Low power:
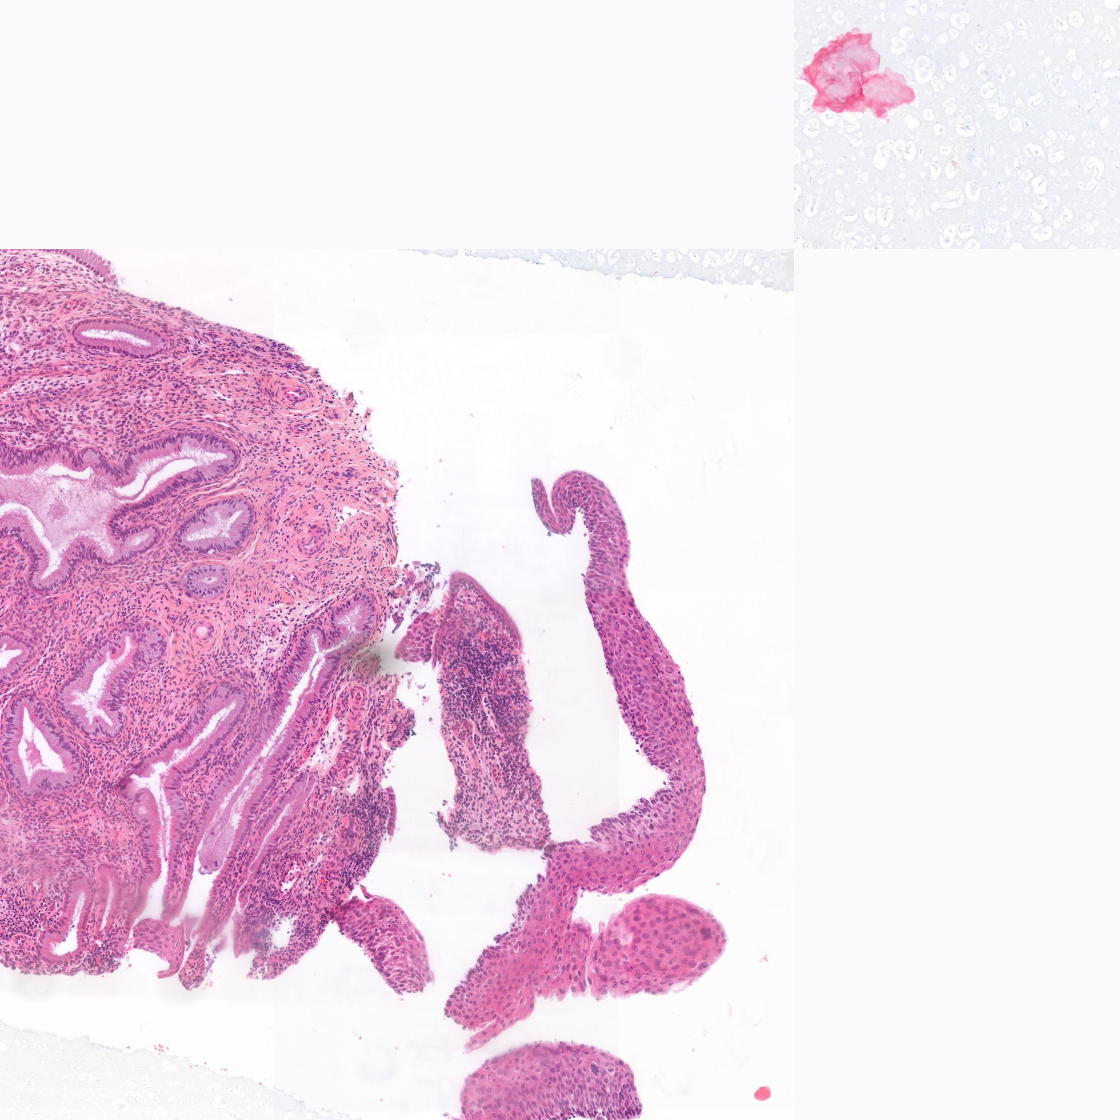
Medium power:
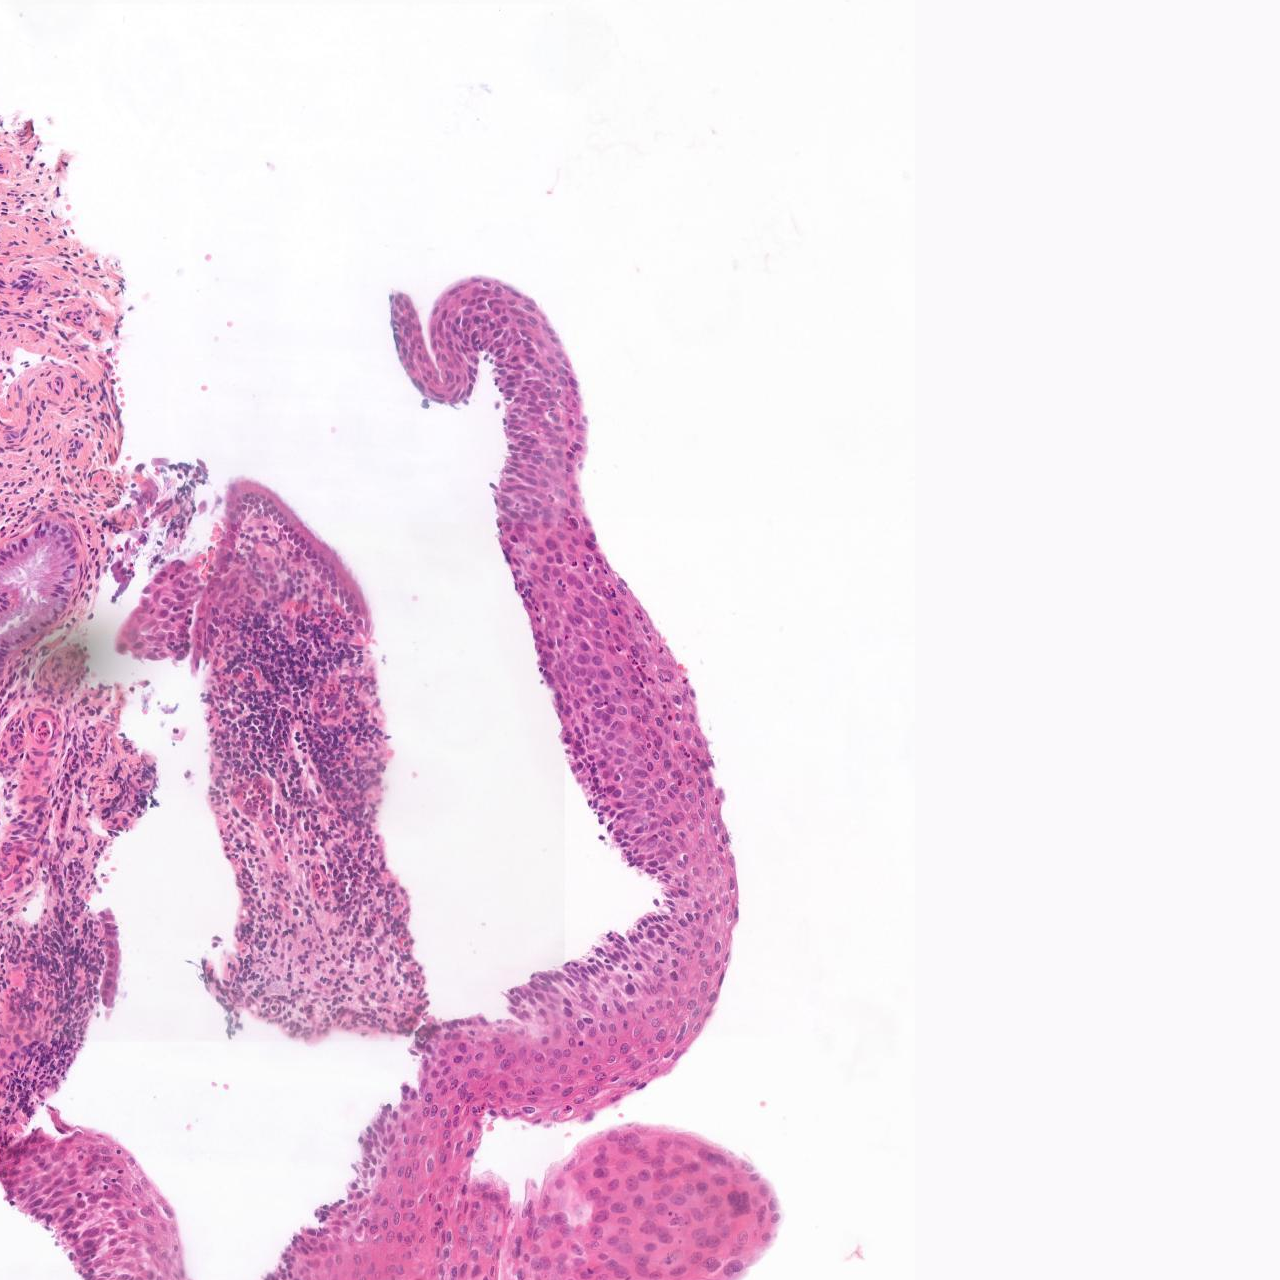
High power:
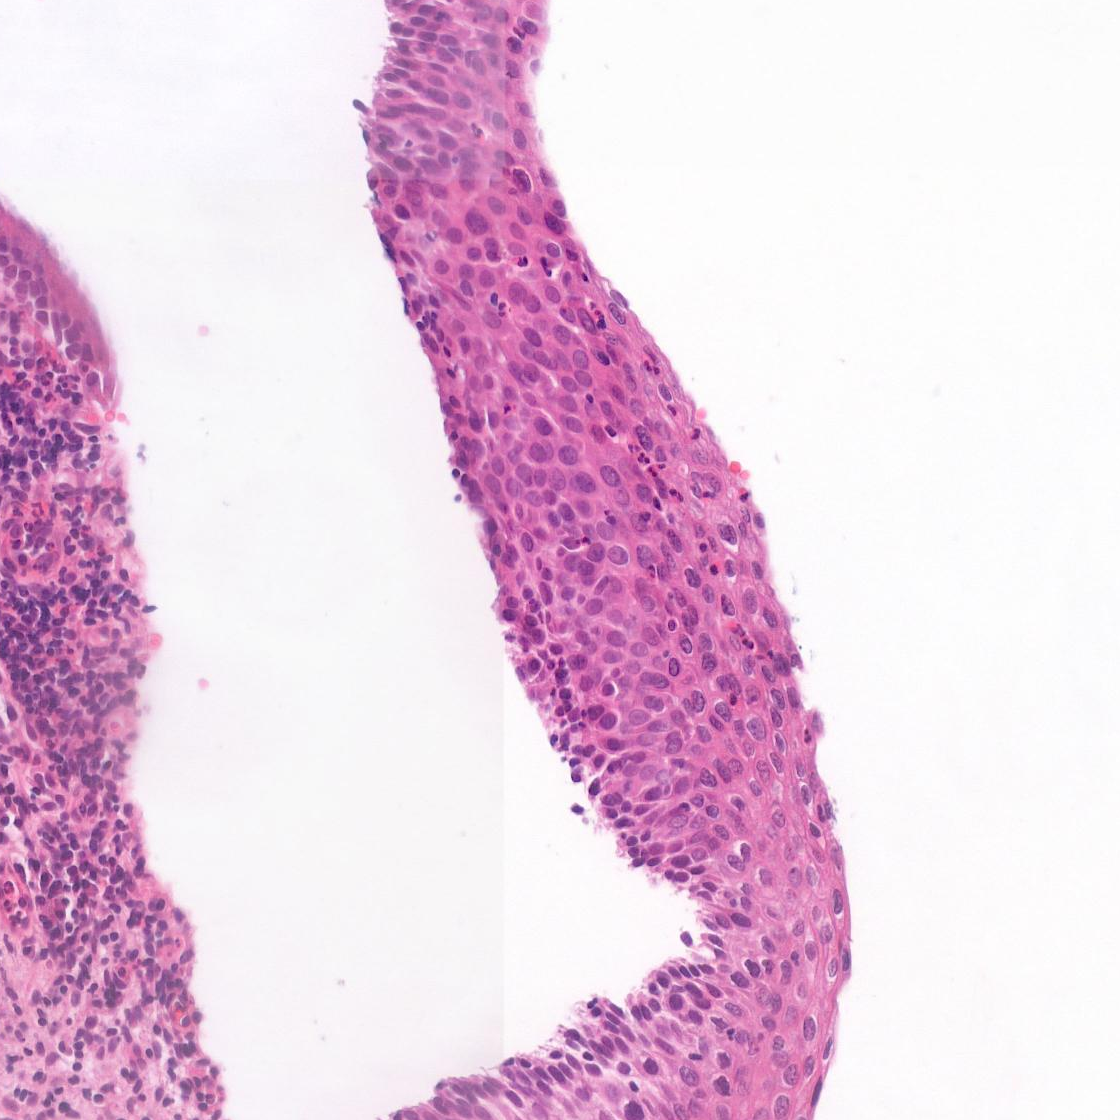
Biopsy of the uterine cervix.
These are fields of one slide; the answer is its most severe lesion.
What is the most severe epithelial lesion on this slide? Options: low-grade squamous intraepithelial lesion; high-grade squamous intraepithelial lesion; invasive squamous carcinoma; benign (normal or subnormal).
High-grade squamous intraepithelial lesion.